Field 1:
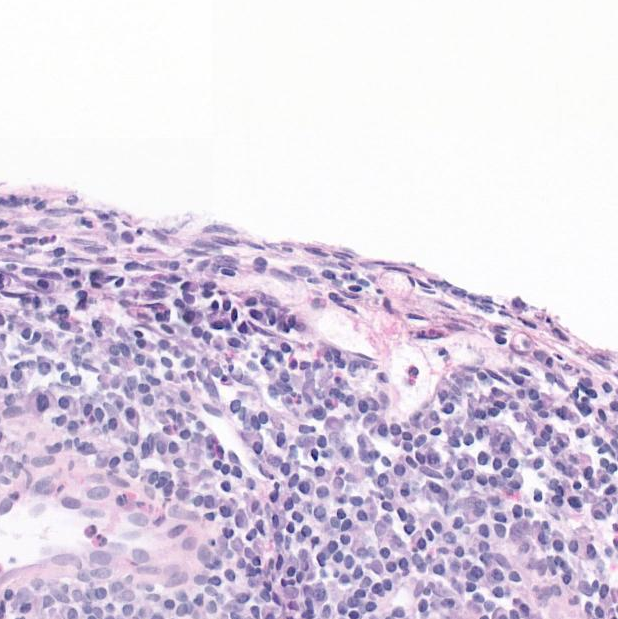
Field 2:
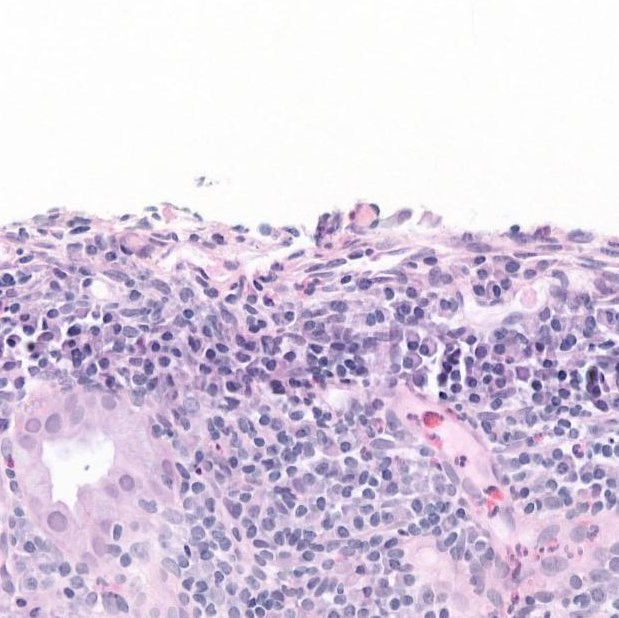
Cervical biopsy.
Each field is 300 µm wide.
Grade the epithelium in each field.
Field 1: benign.
Field 2: benign.